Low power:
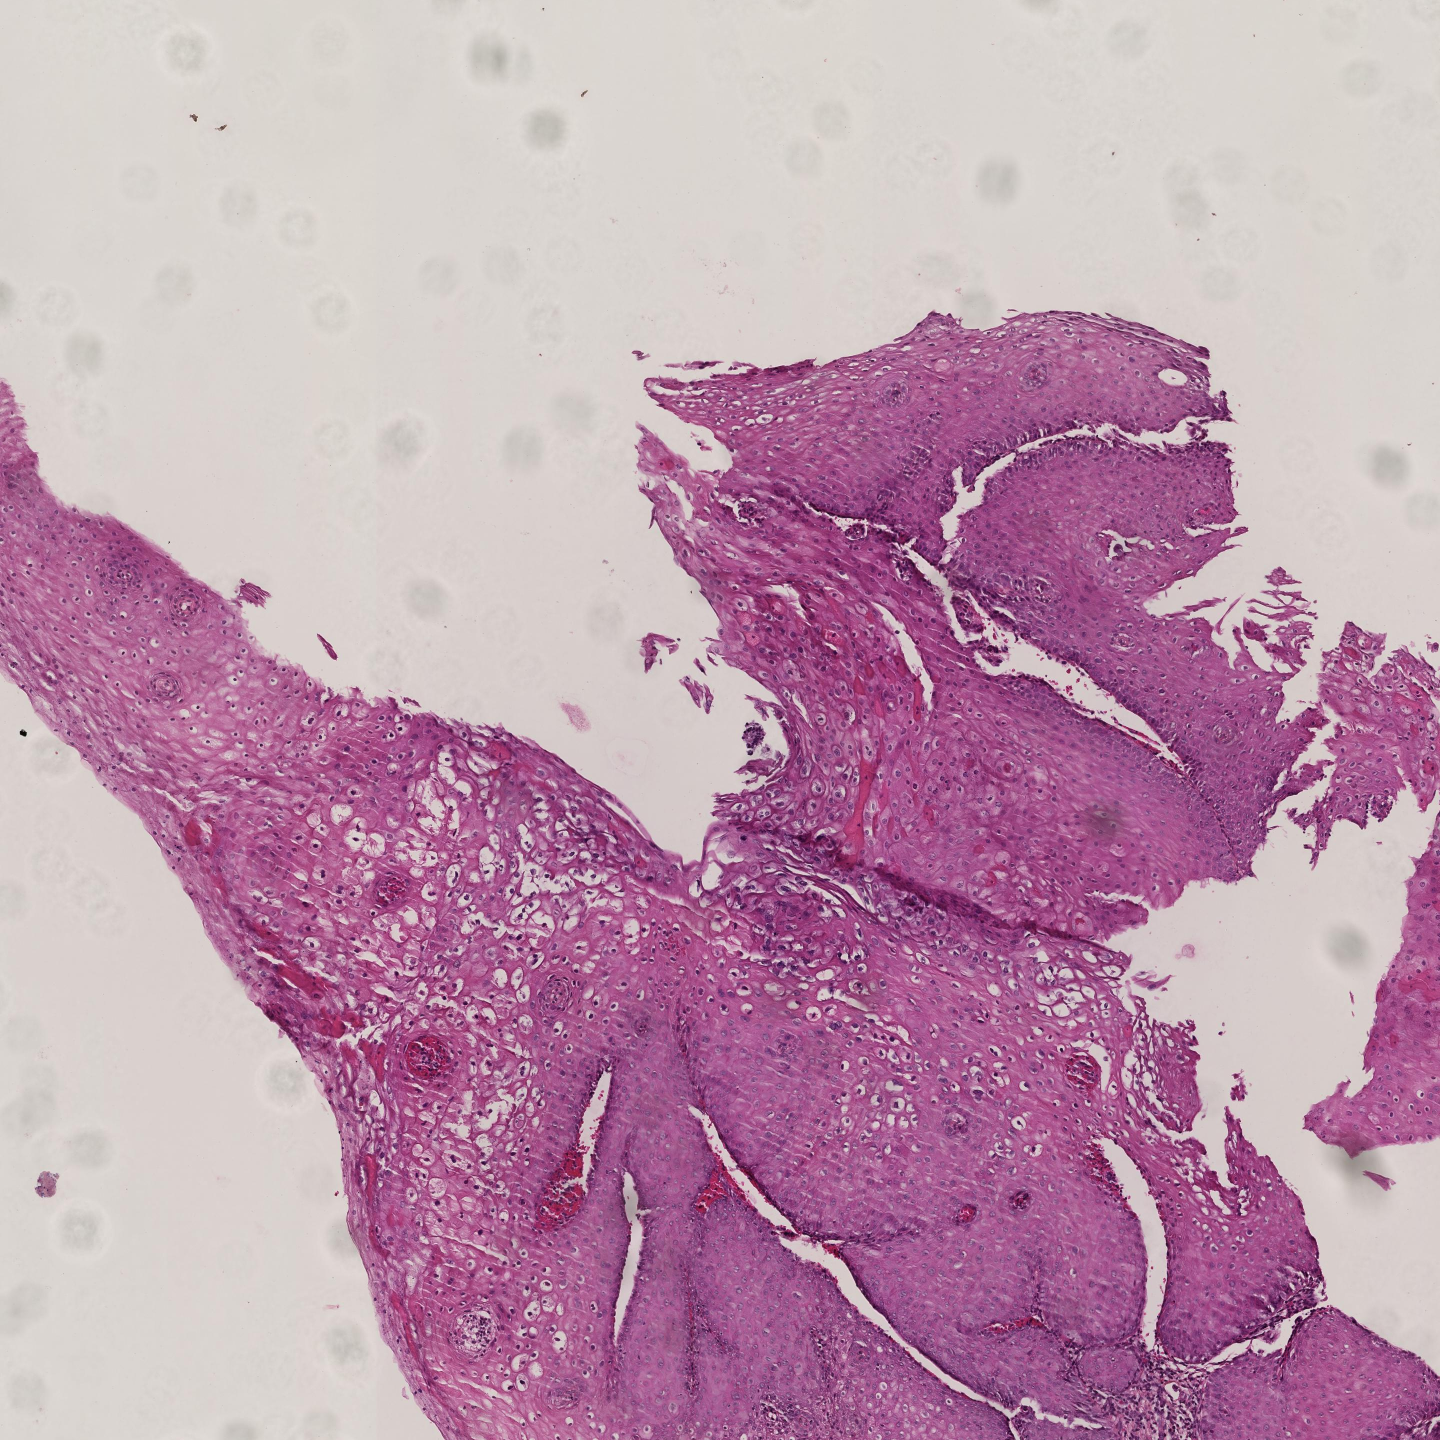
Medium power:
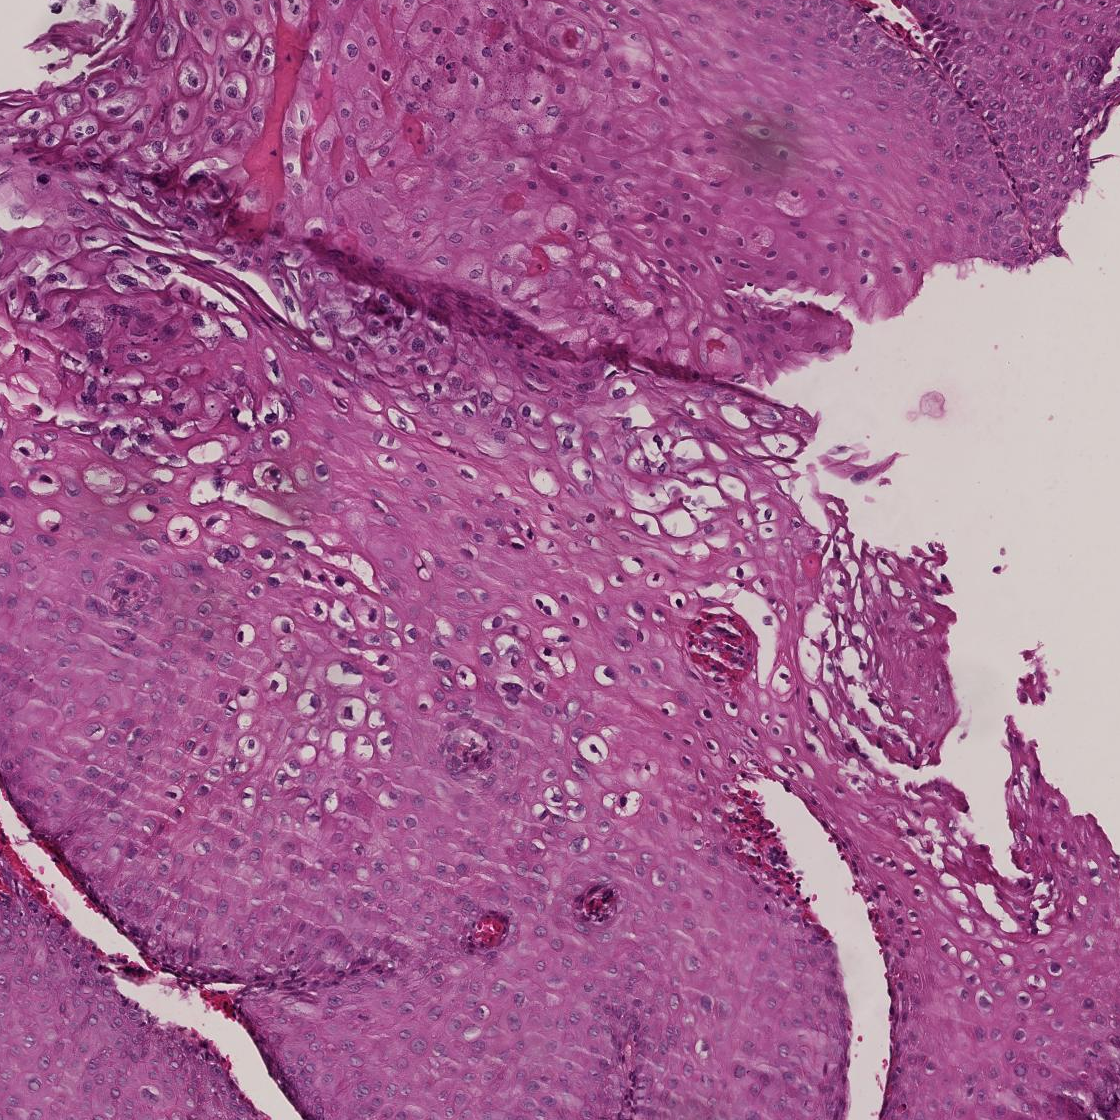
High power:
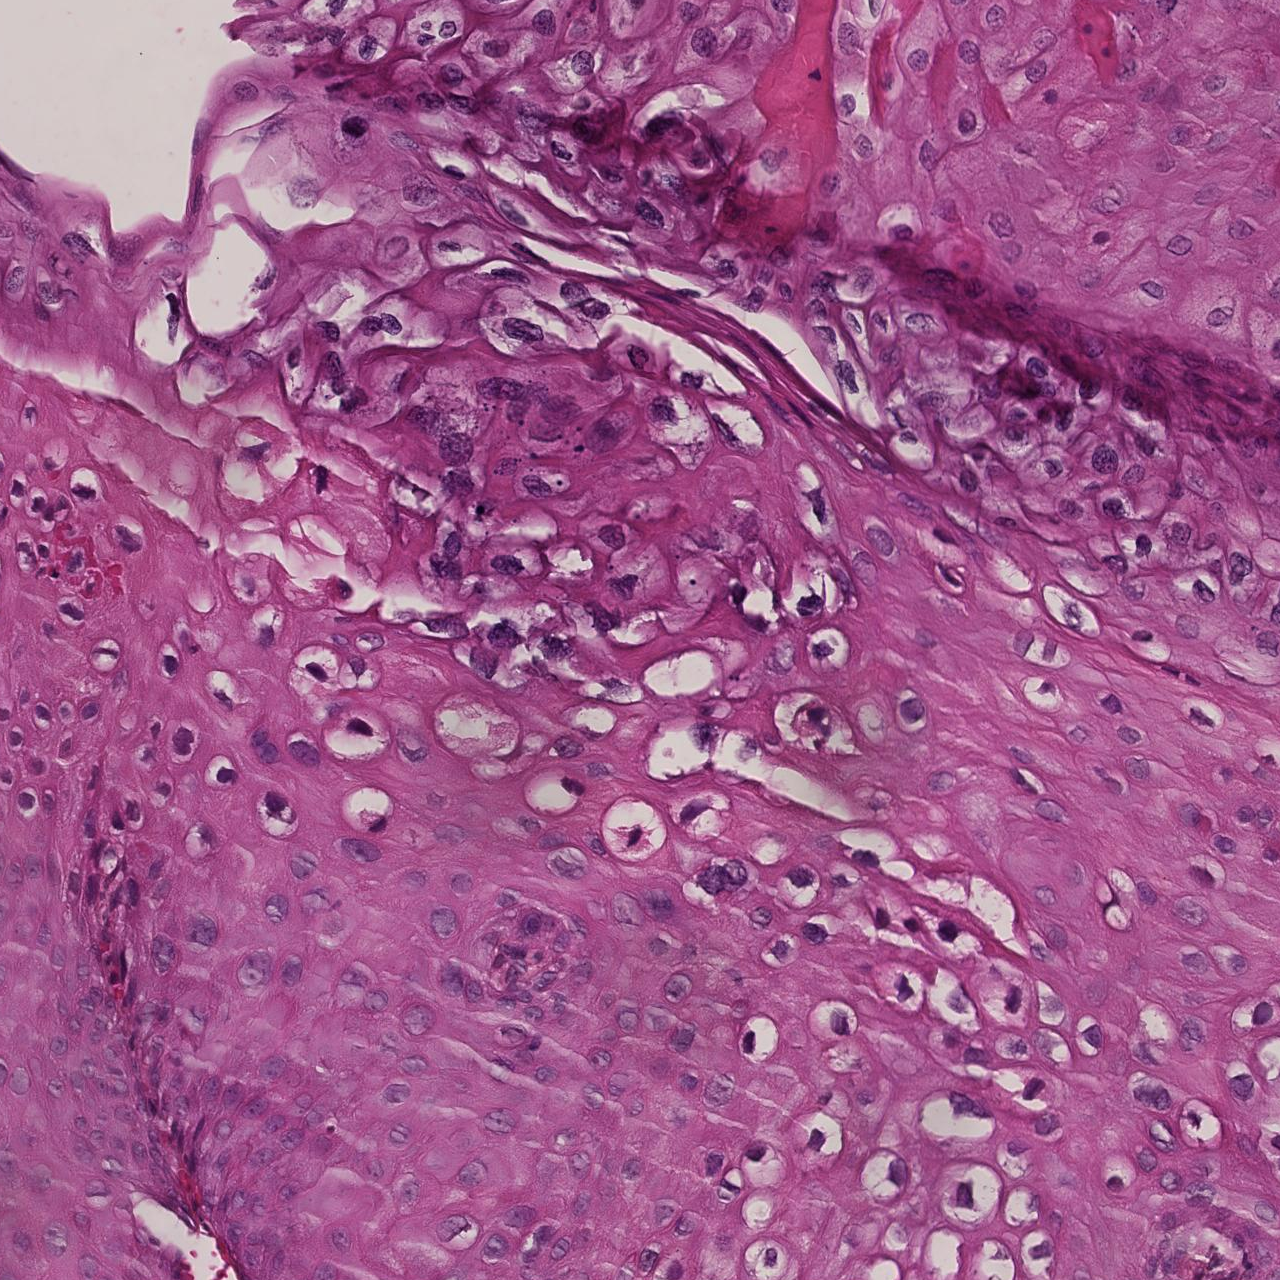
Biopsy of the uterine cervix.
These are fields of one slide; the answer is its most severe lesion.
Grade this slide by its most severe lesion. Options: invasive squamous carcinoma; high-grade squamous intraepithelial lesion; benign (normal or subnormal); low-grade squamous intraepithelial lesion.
Low-grade squamous intraepithelial lesion.